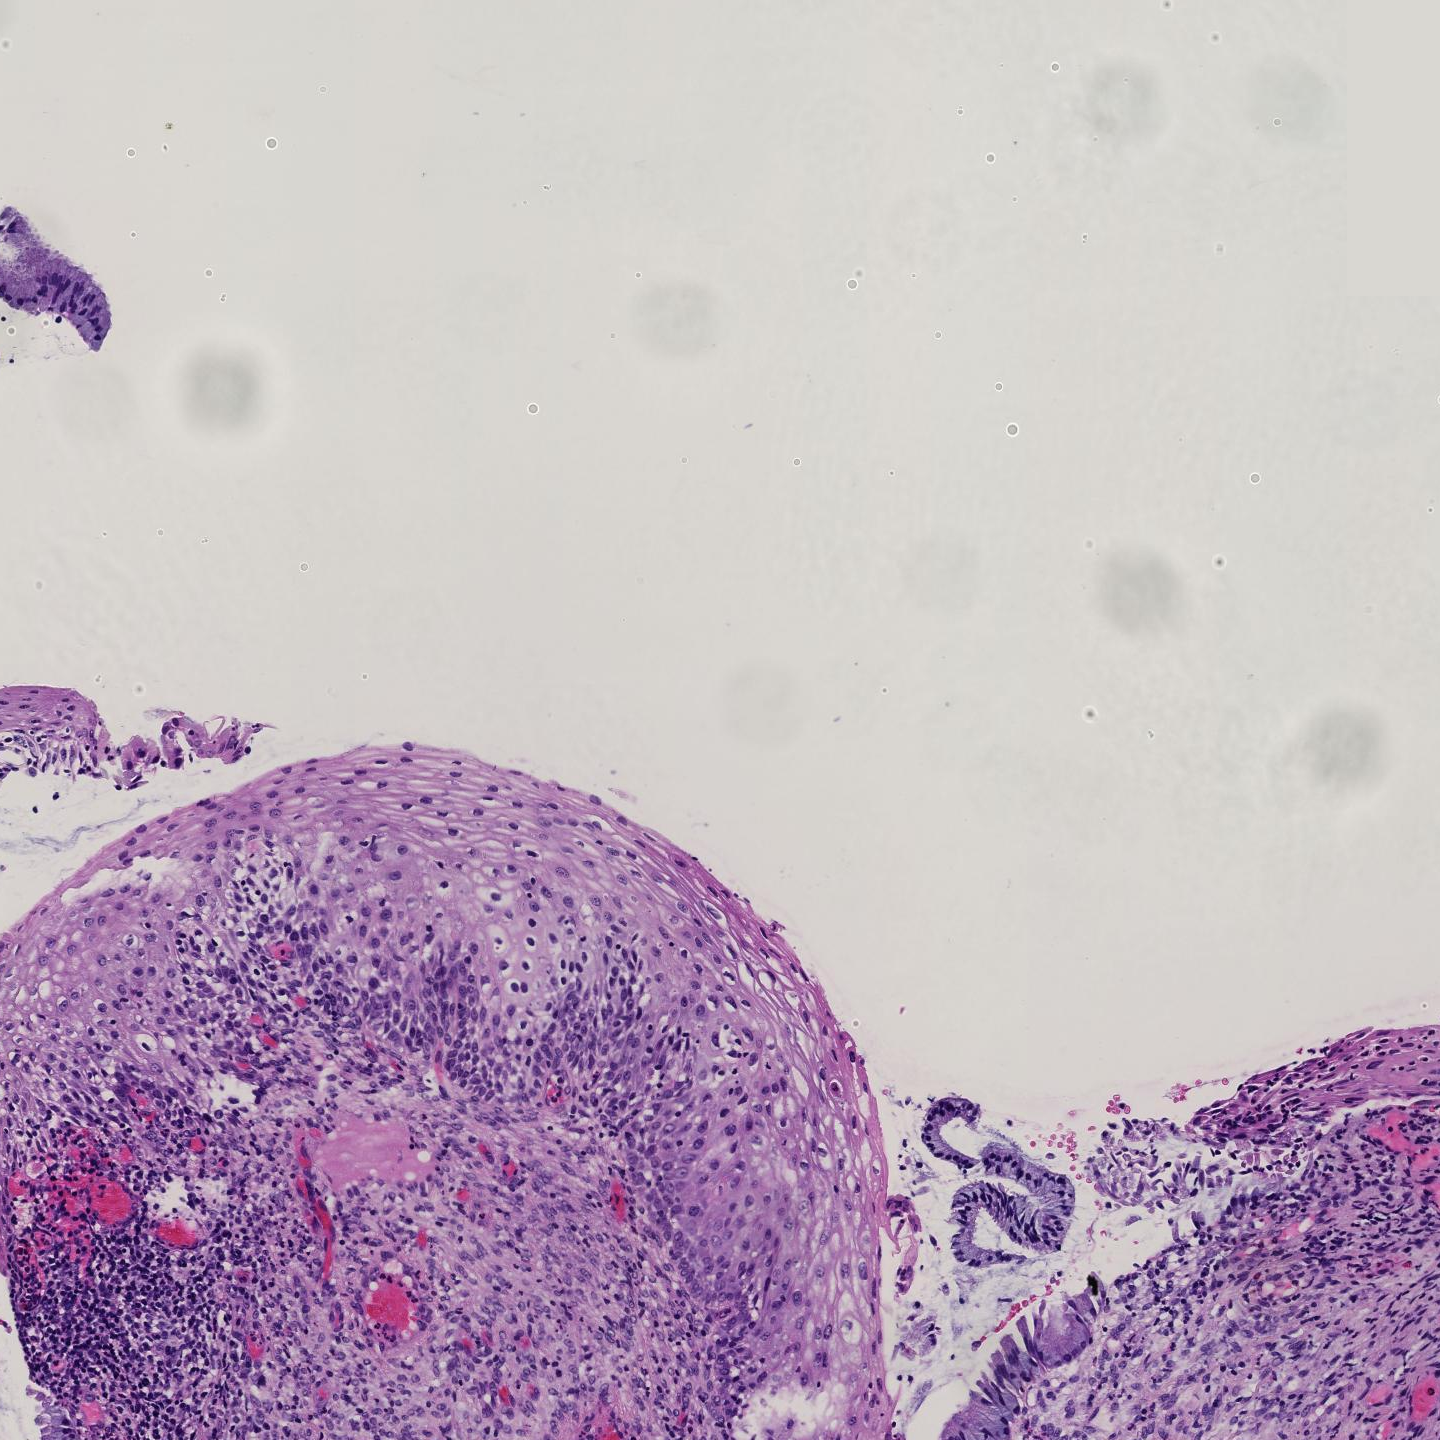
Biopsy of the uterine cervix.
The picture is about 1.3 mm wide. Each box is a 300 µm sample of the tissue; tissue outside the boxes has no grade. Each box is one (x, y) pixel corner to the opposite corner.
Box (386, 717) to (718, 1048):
Low-grade squamous intraepithelial lesion.
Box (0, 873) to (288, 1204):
Low-grade squamous intraepithelial lesion.
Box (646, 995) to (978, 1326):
Low-grade squamous intraepithelial lesion.